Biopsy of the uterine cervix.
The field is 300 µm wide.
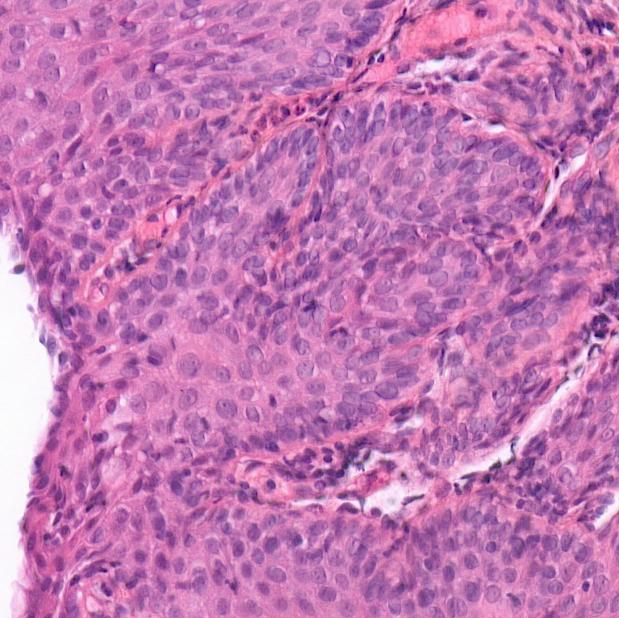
LSIL (low-grade squamous intraepithelial lesion).